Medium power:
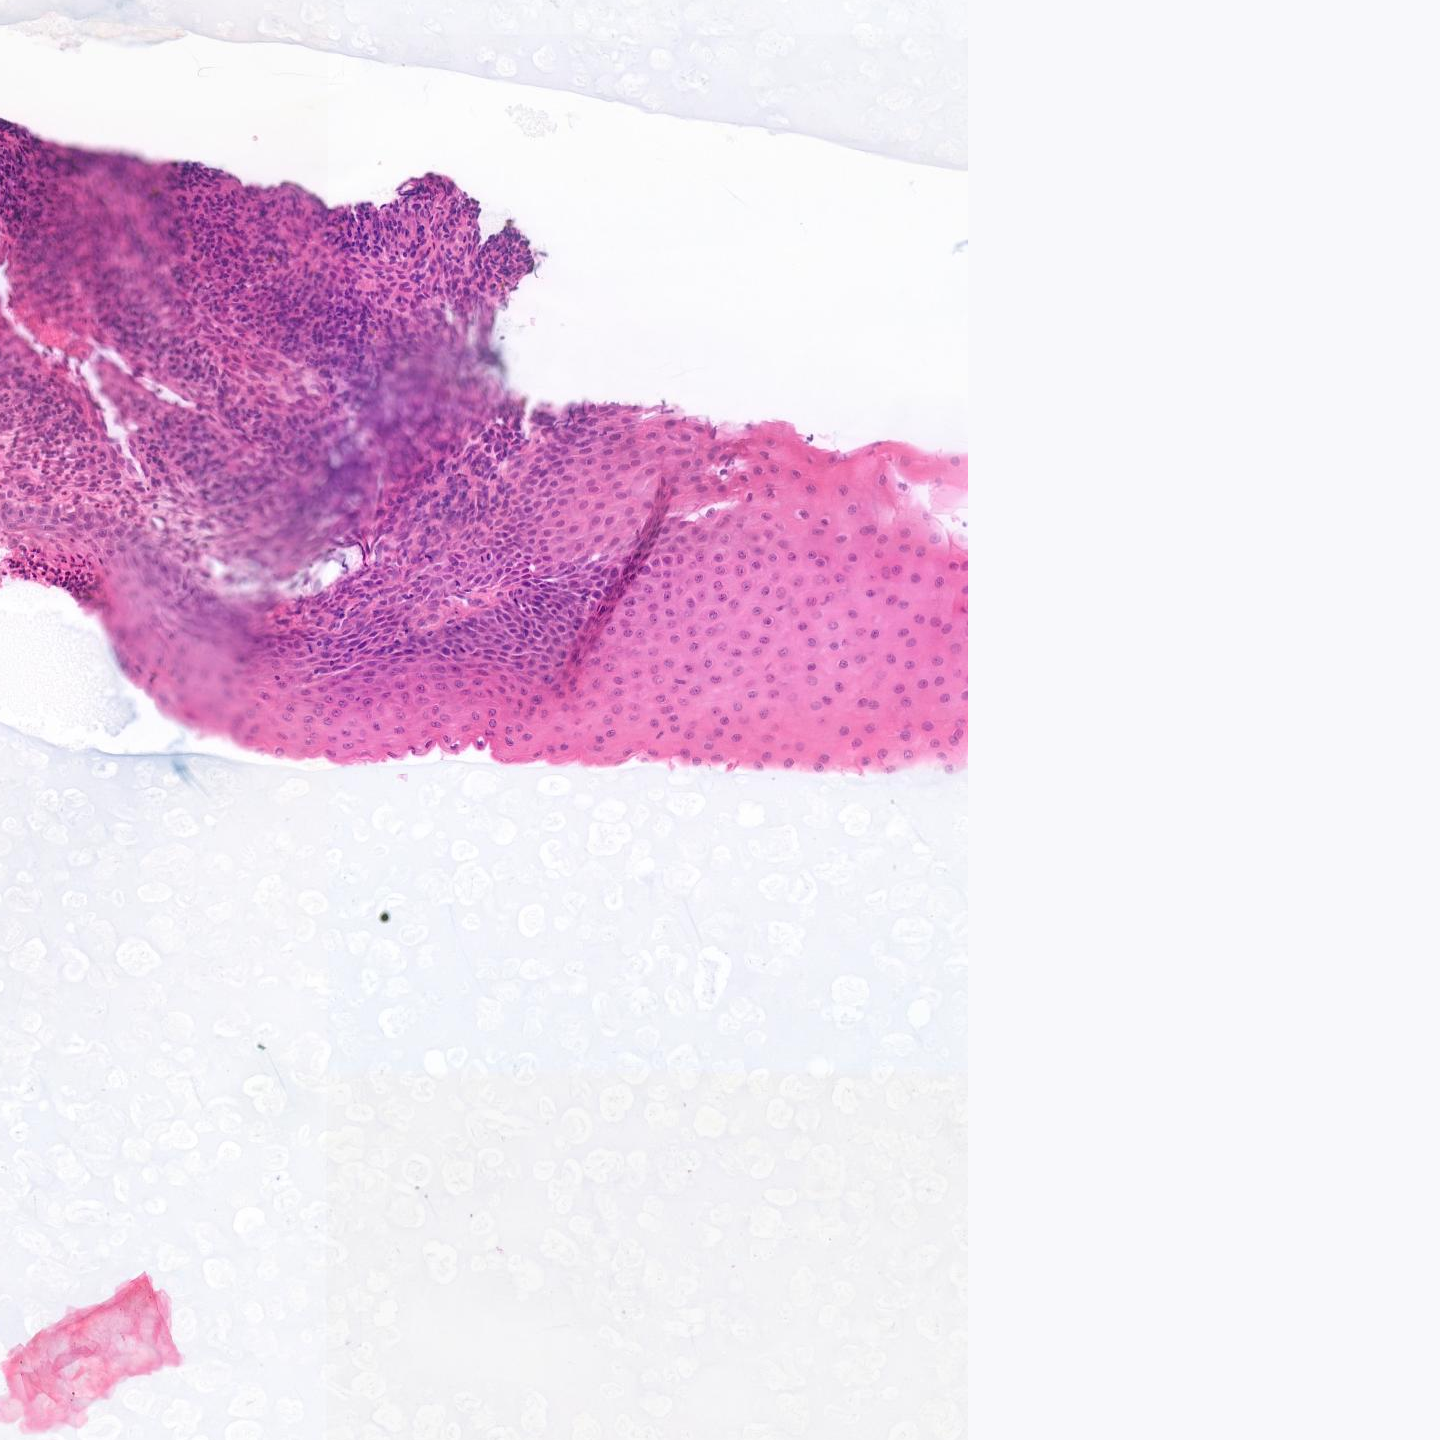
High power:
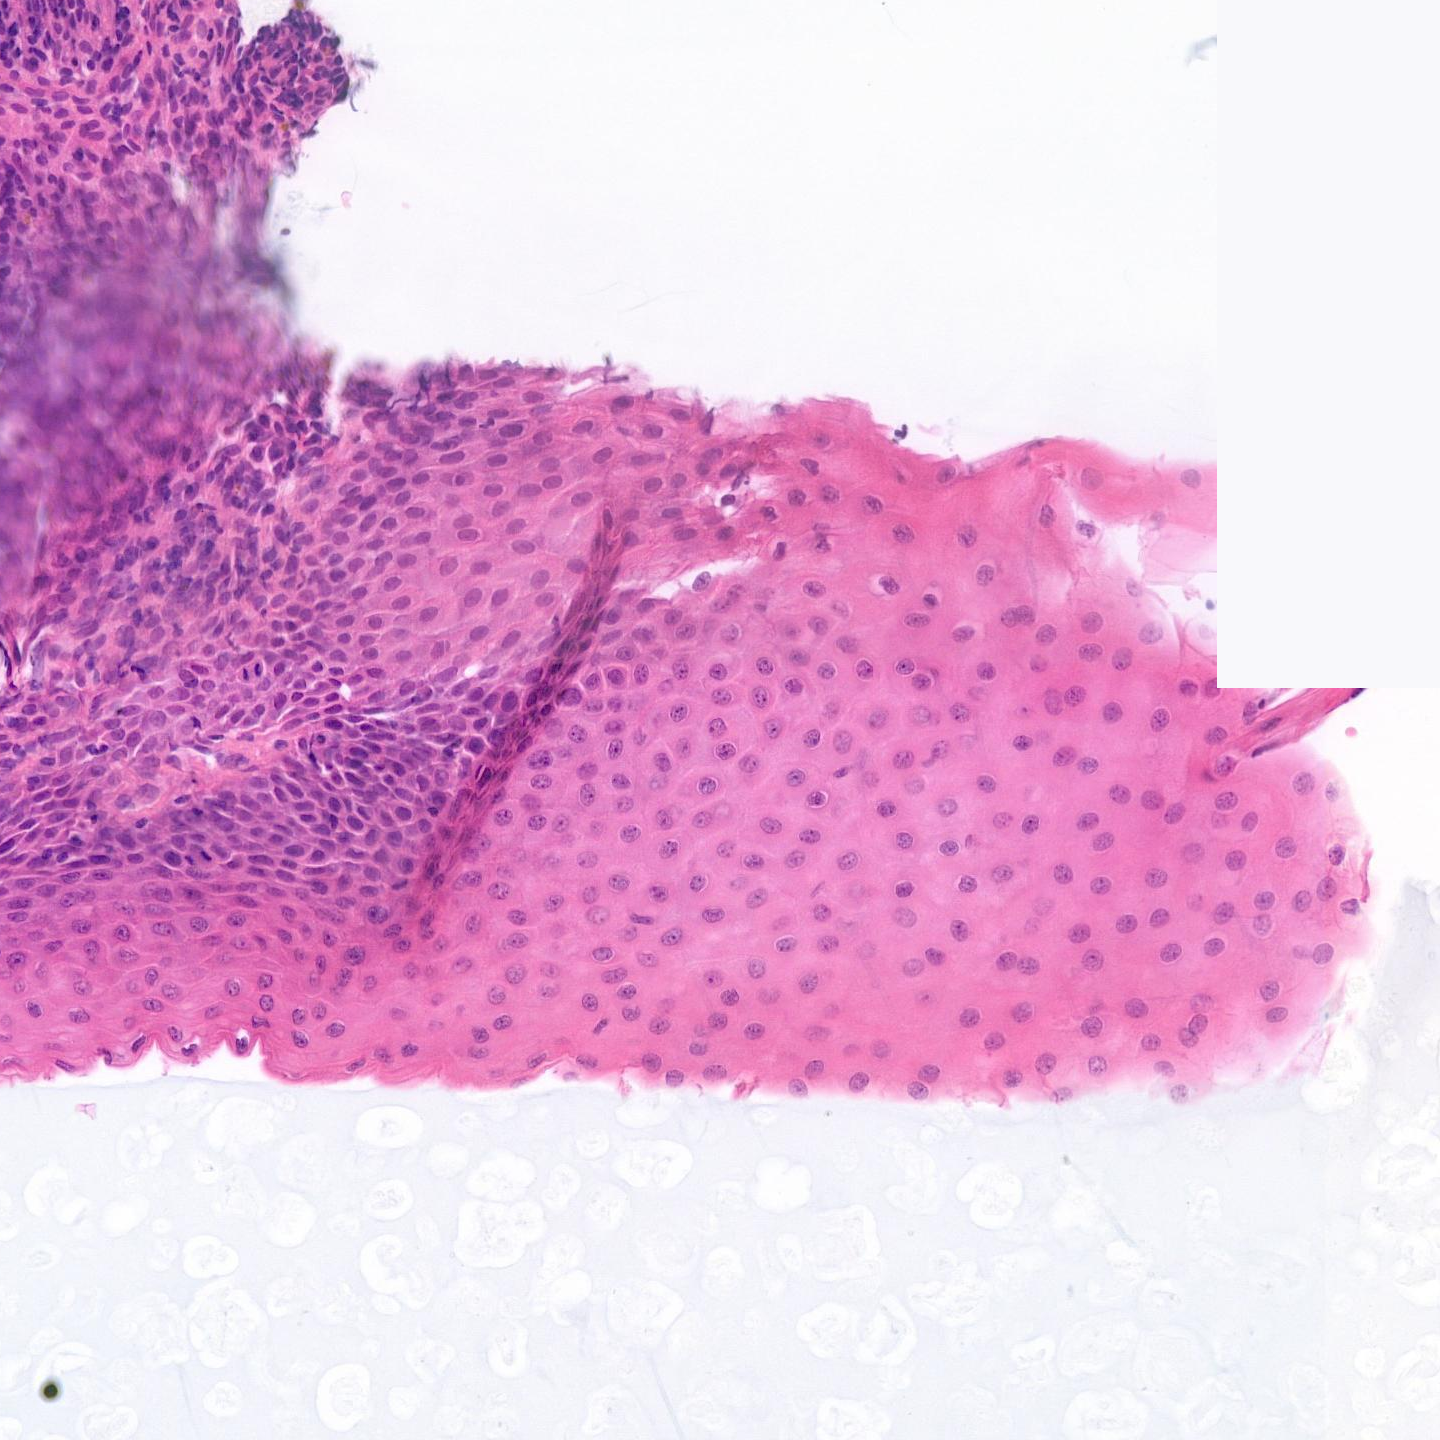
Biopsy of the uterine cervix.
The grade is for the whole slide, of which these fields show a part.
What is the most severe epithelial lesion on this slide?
Most severe finding on the slide: benign (normal or subnormal).